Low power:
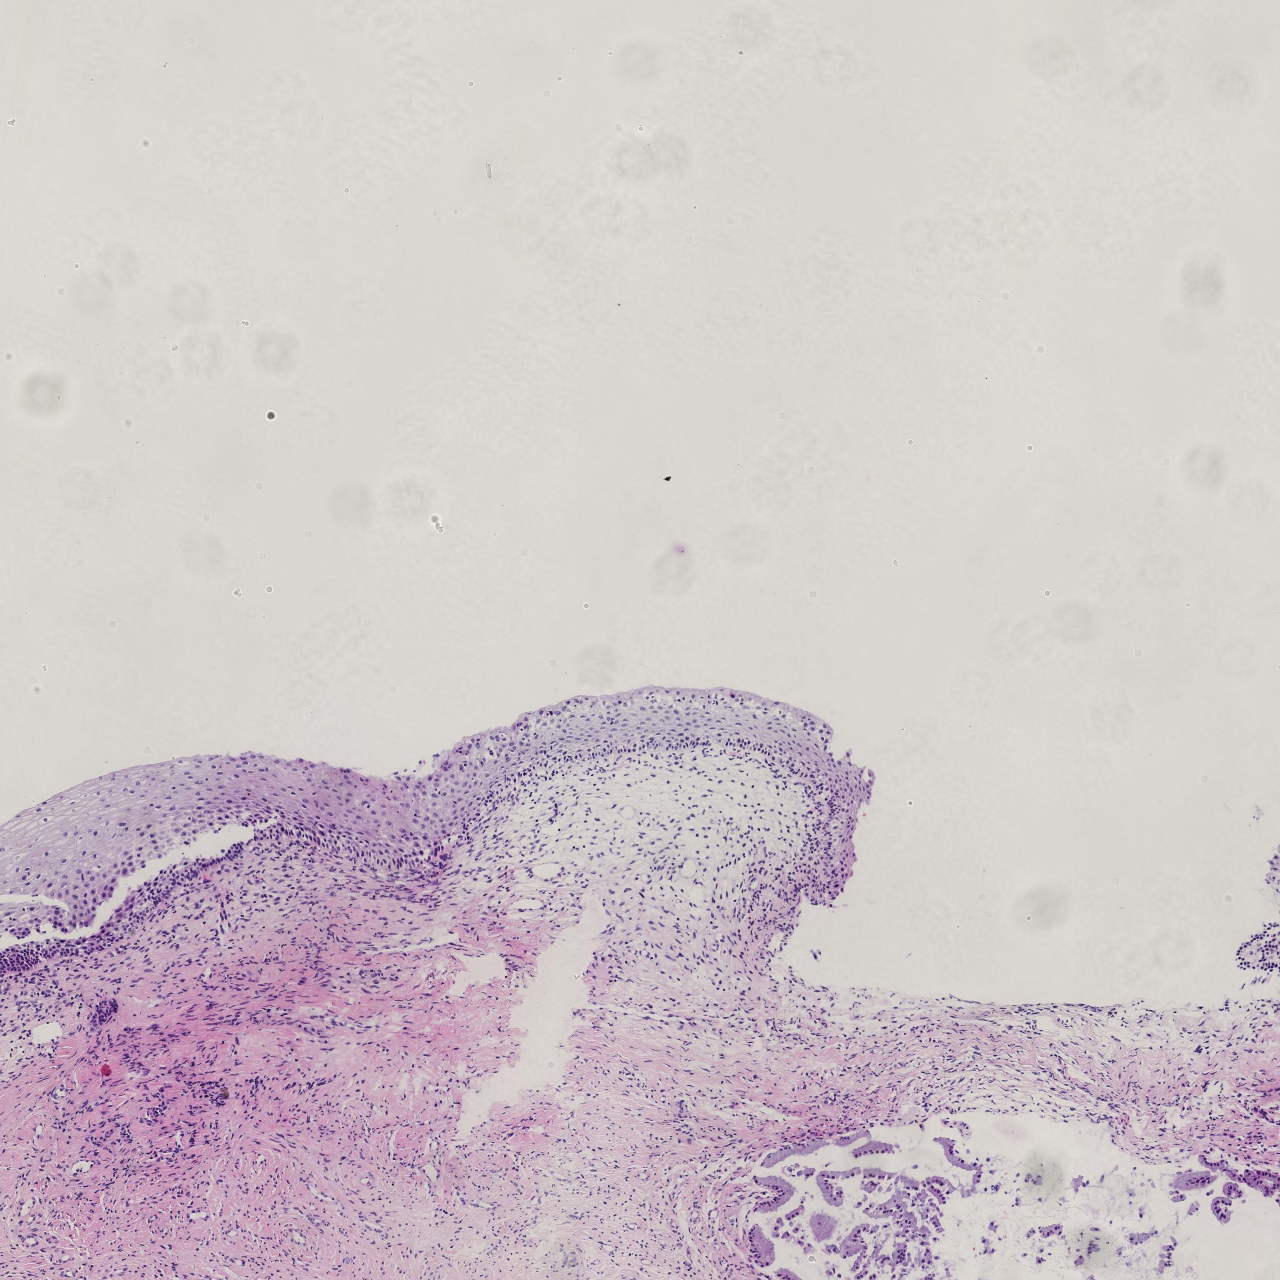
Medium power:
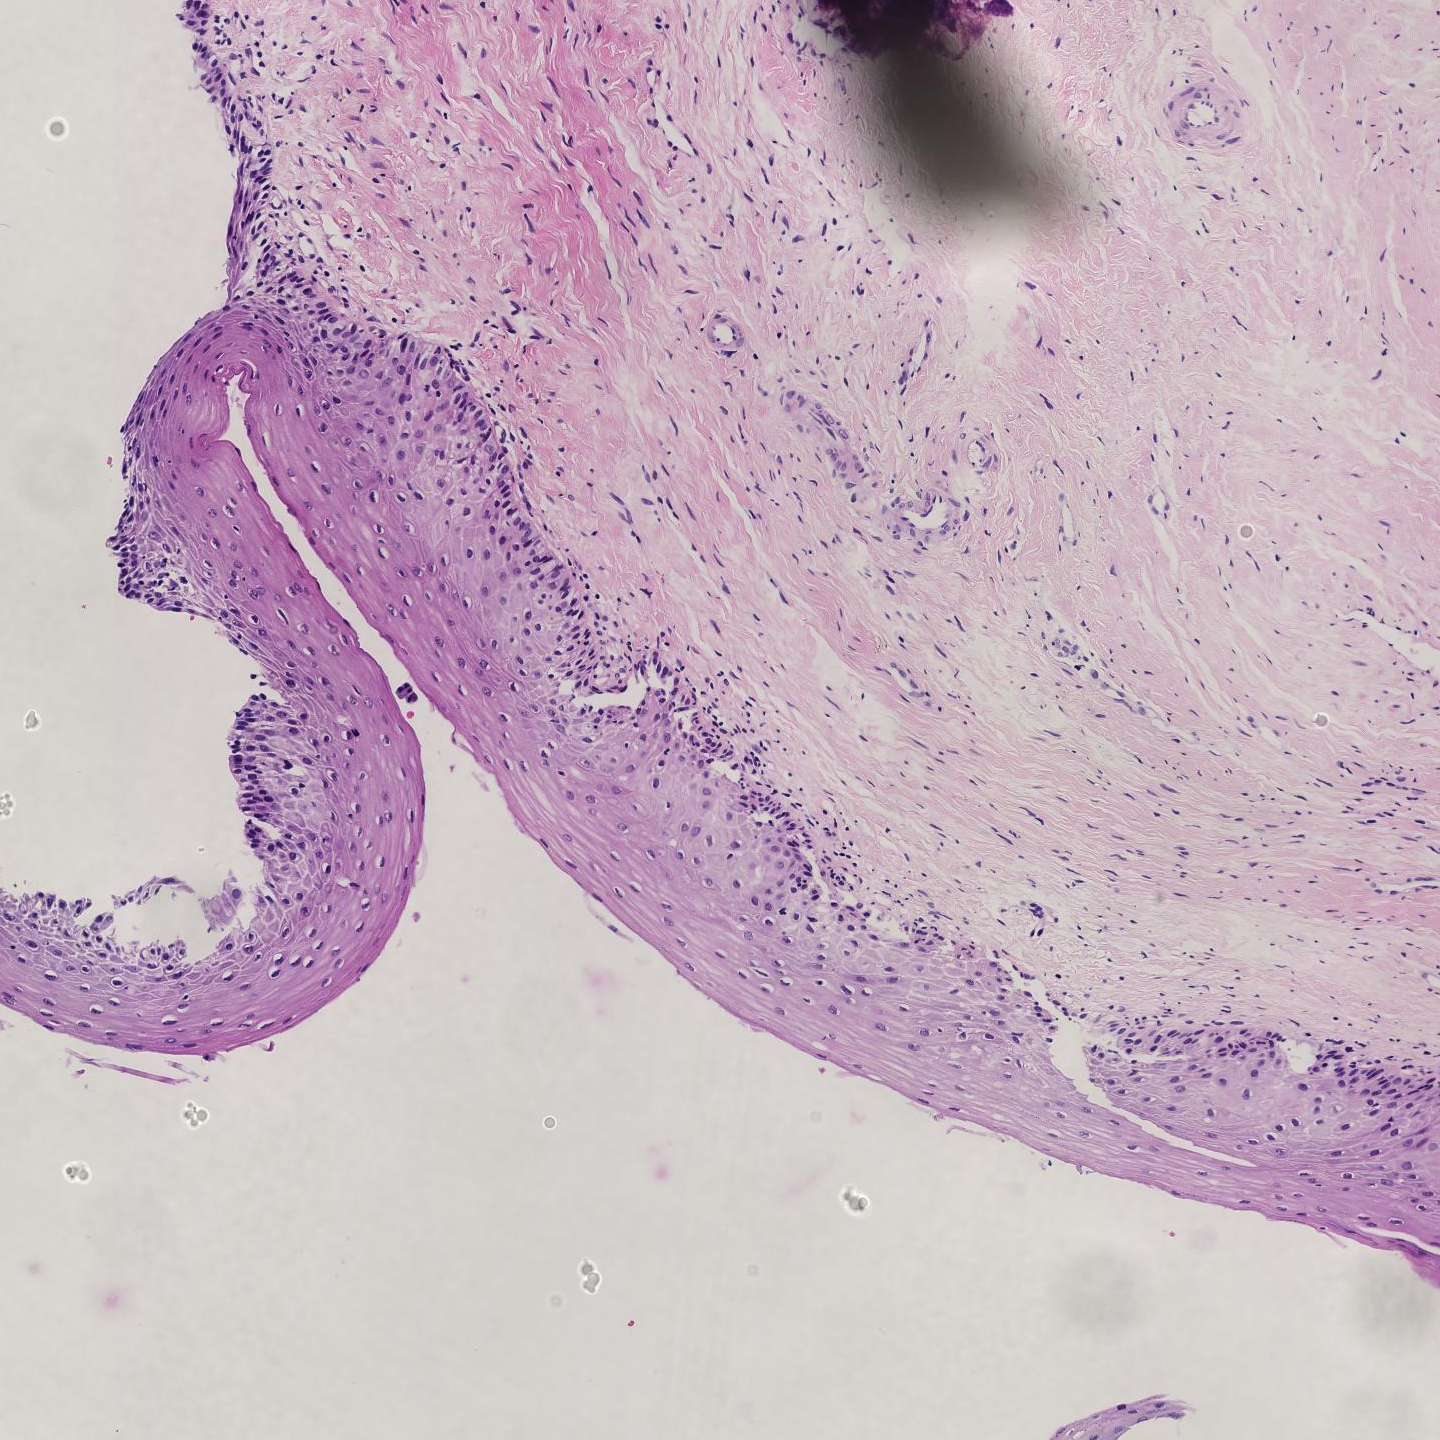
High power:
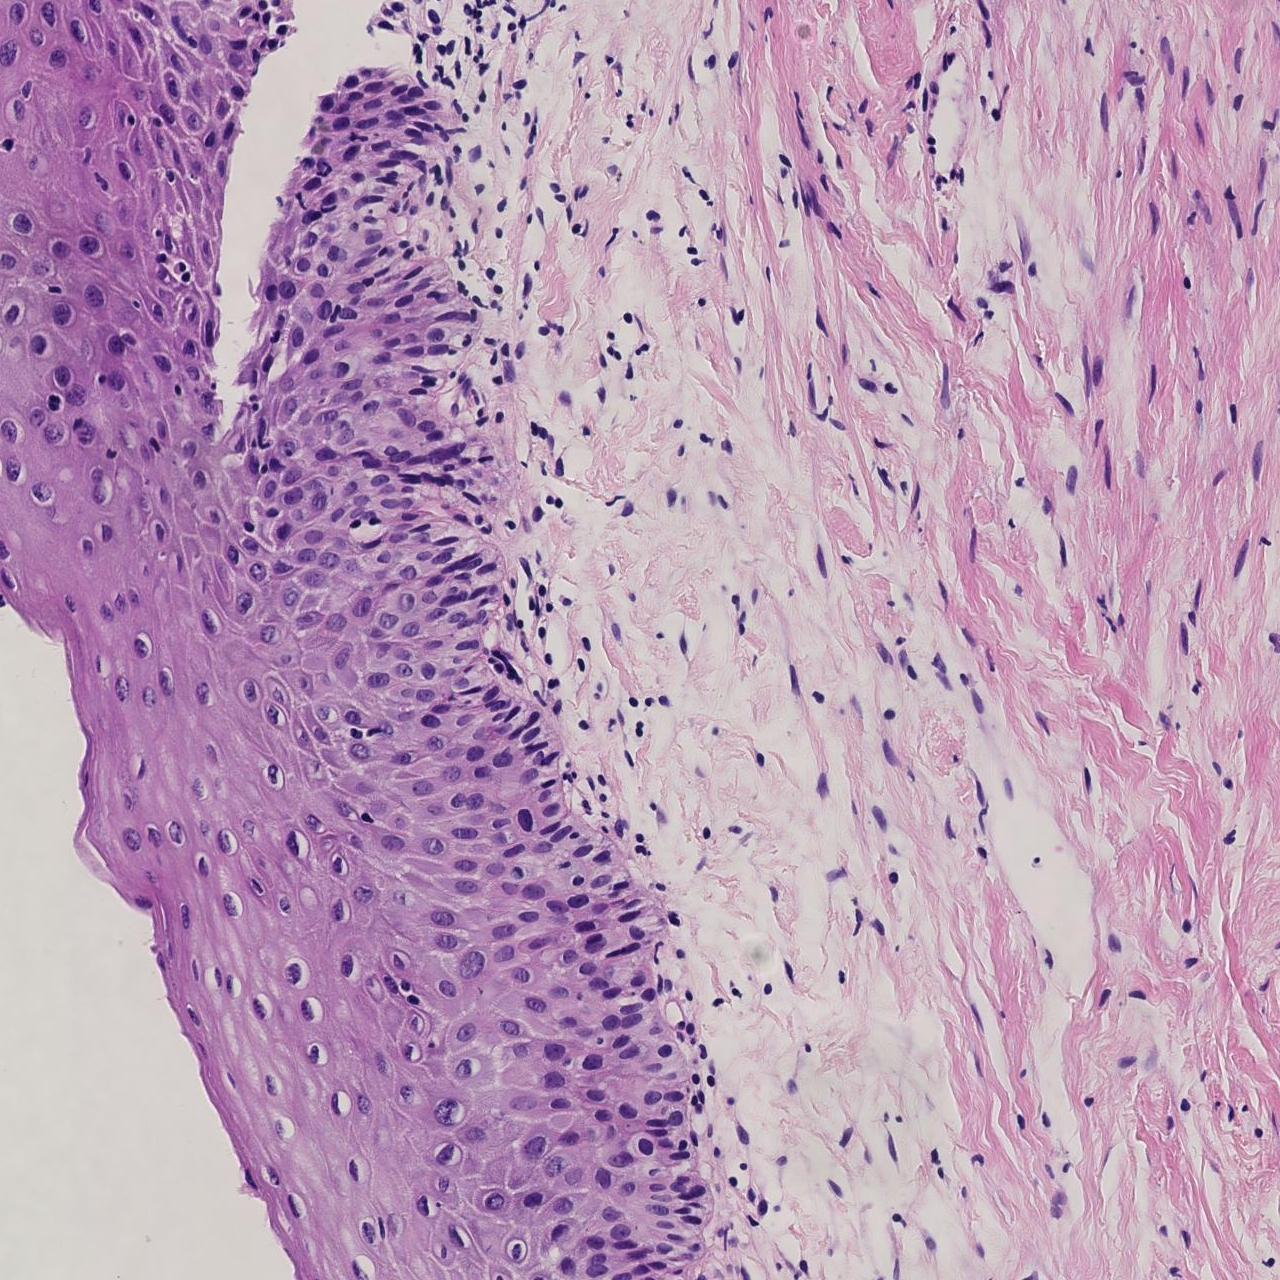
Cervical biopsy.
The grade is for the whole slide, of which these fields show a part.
Slide grade: benign.